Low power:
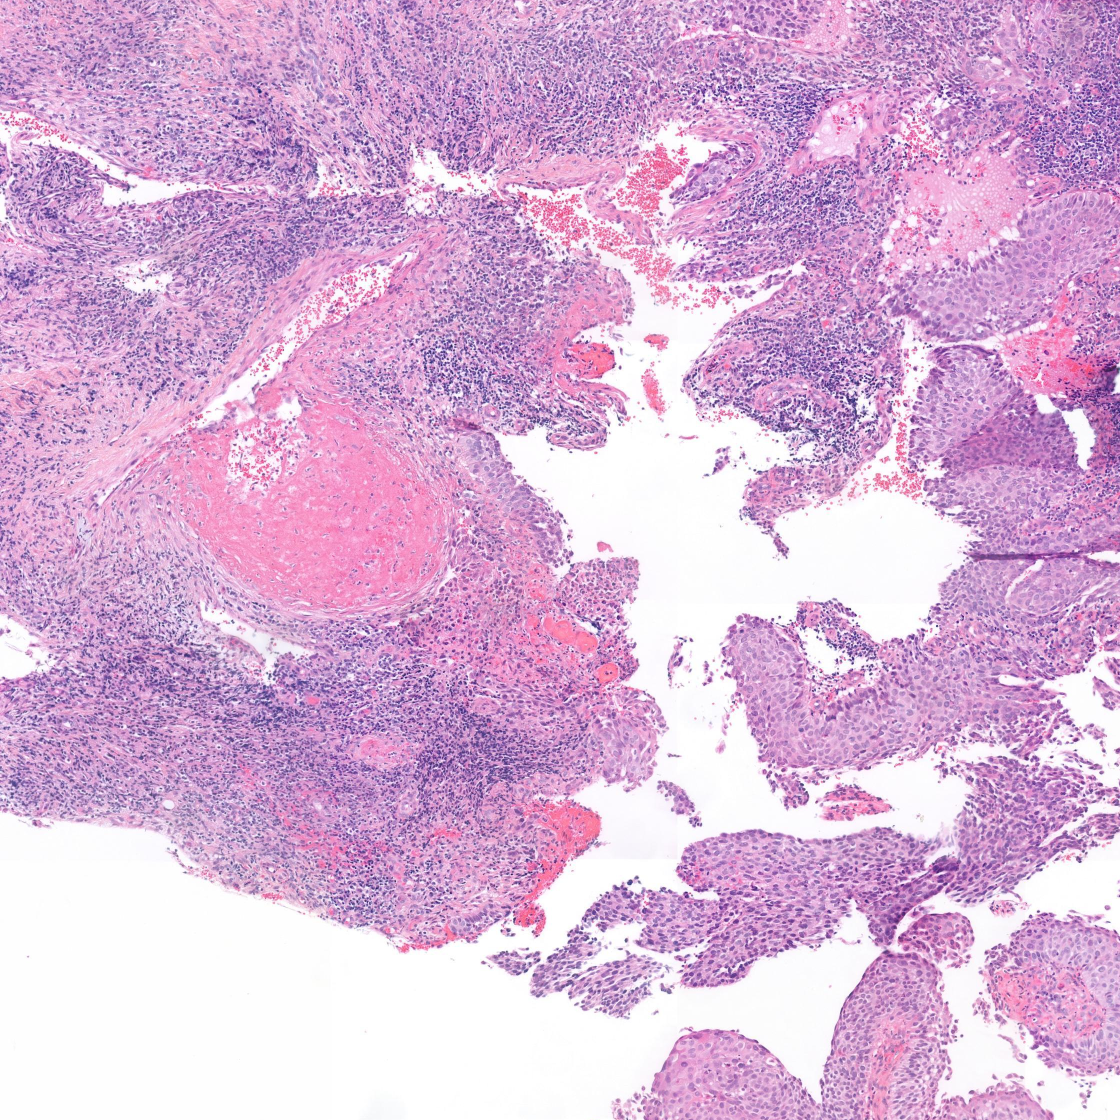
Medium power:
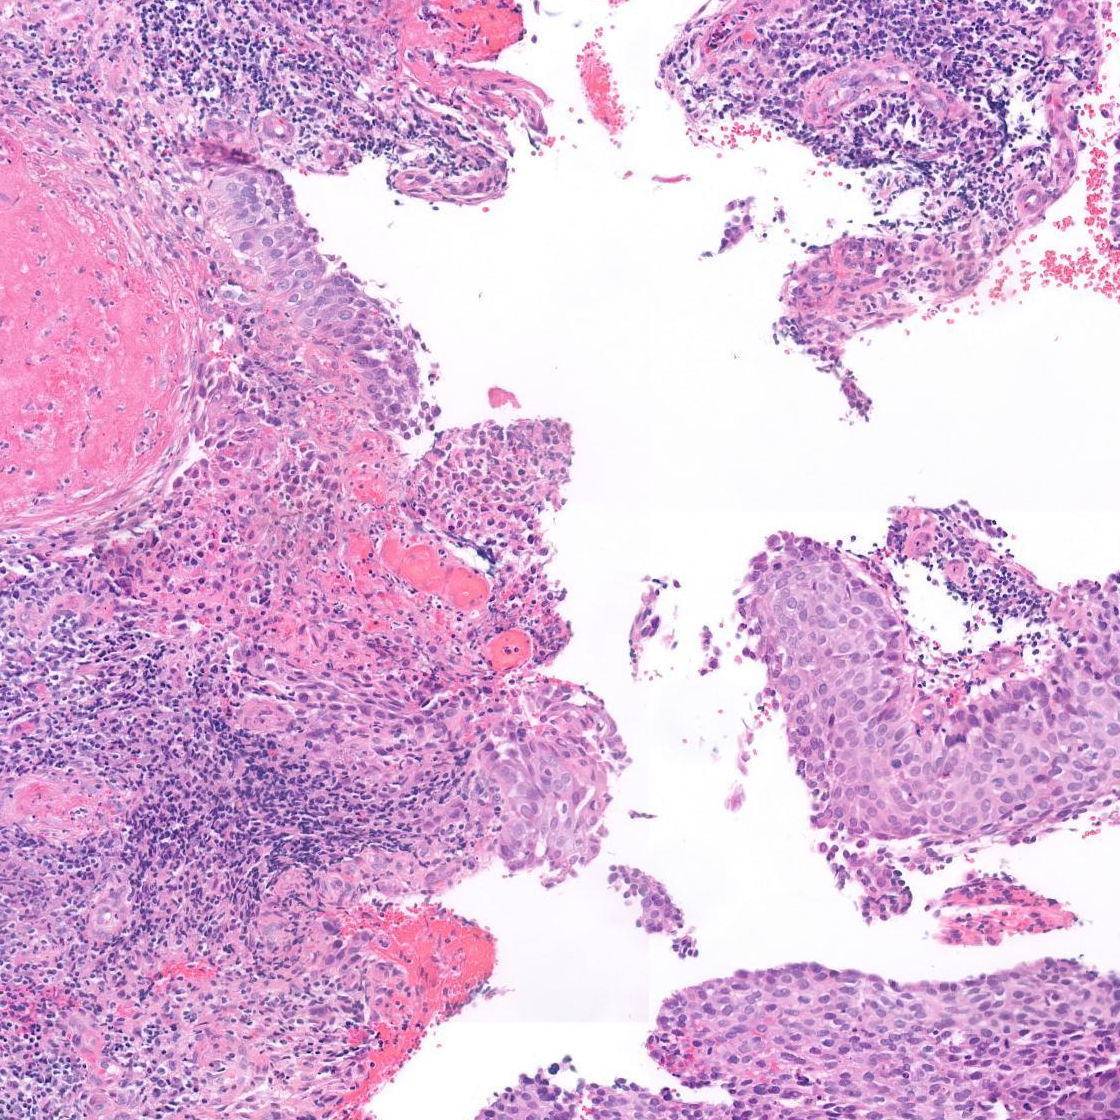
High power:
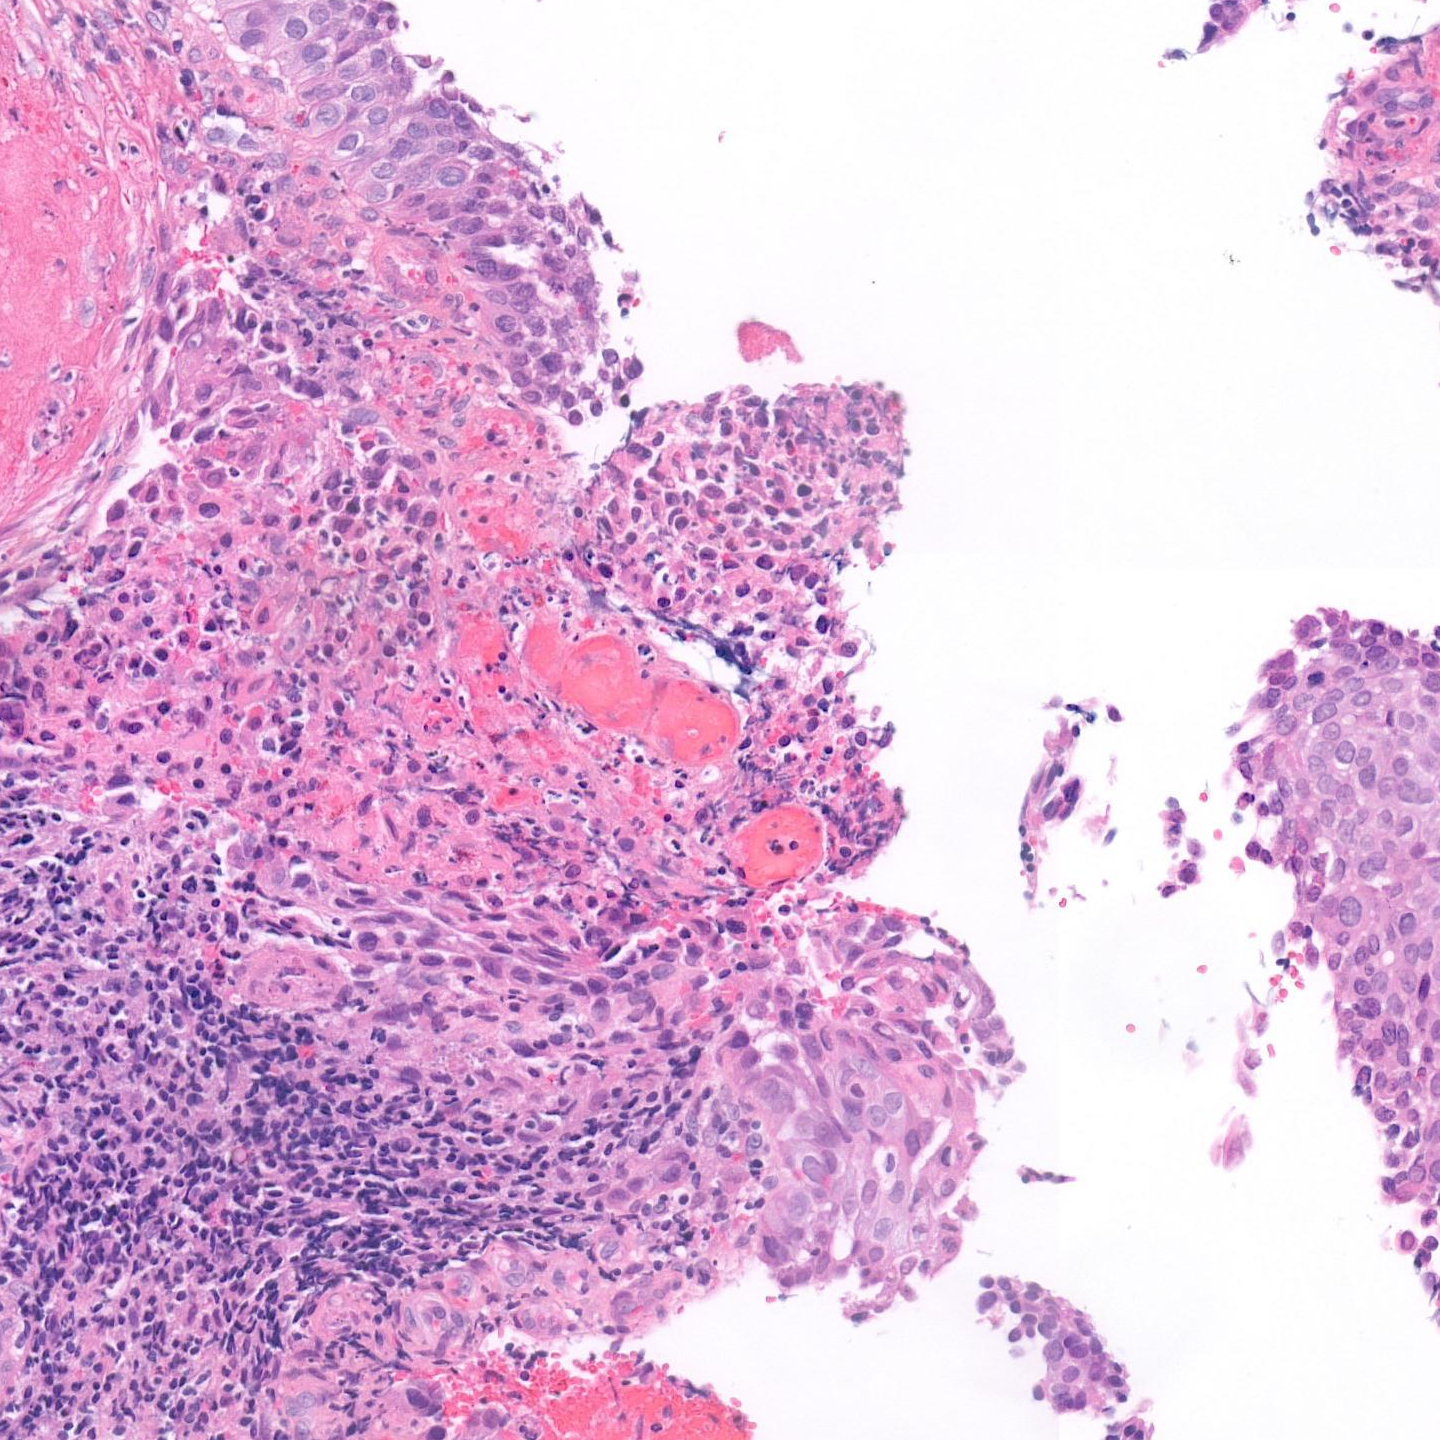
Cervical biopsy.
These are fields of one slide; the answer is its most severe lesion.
Most severe finding on the slide: invasive cancer (squamous carcinoma).